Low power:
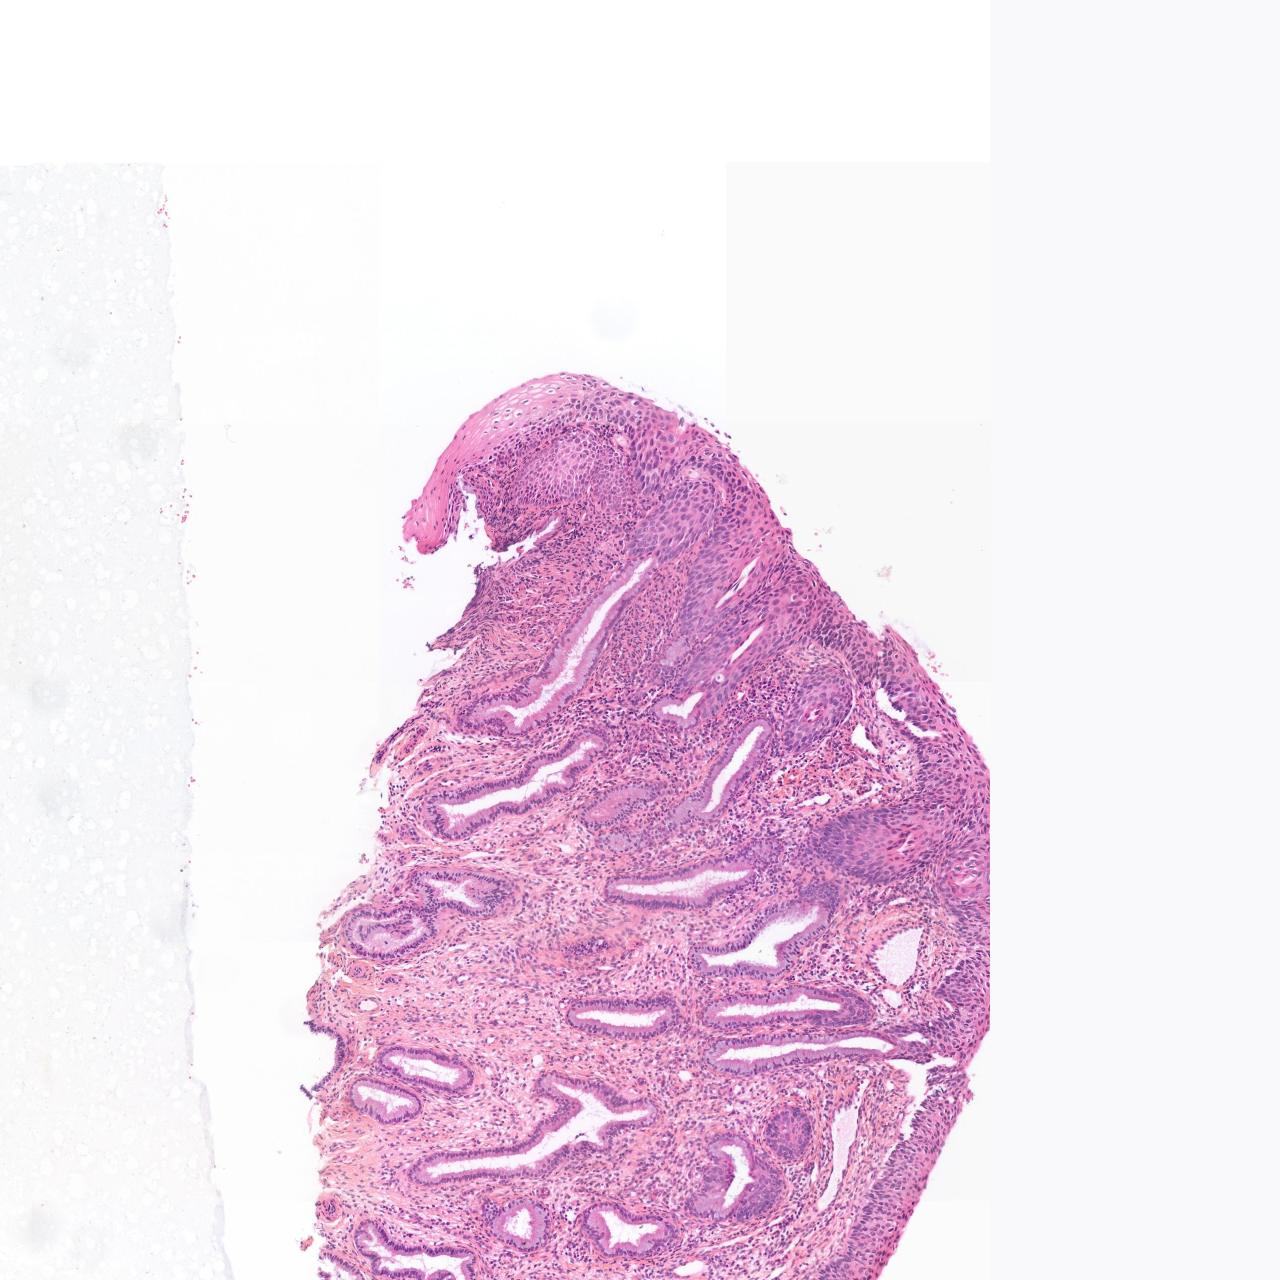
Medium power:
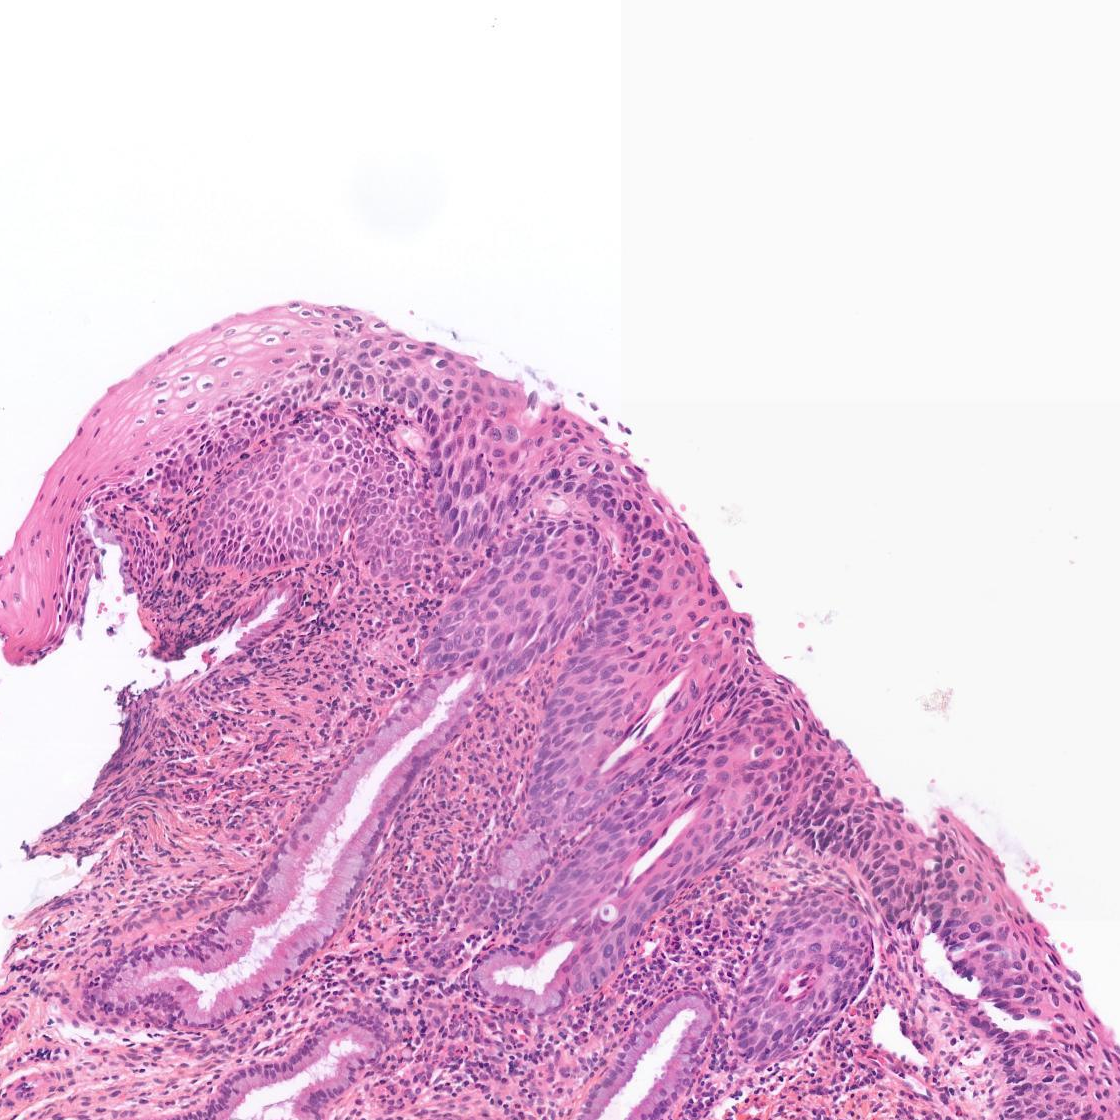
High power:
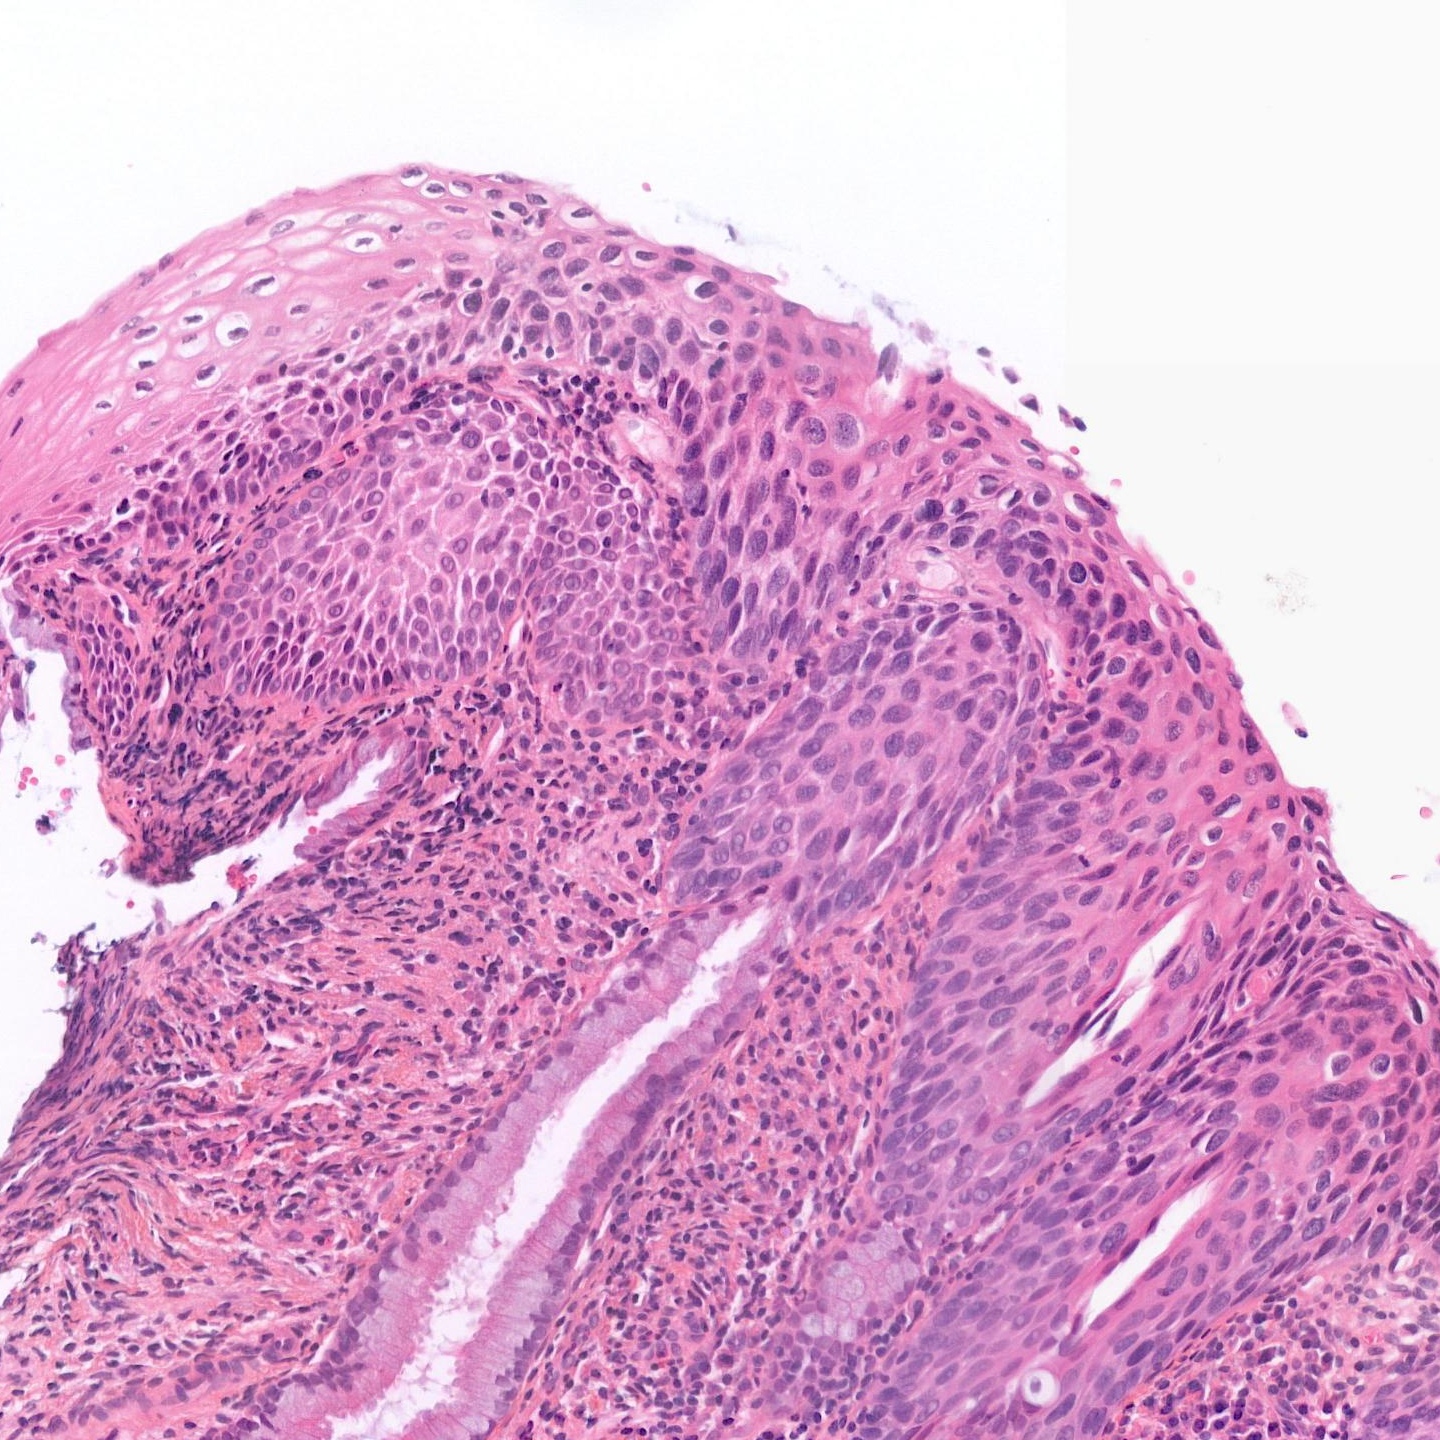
Biopsy of the uterine cervix.
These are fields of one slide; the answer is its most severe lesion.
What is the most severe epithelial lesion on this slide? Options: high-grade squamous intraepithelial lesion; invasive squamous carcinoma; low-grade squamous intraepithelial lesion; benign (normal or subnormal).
High-grade squamous intraepithelial lesion.